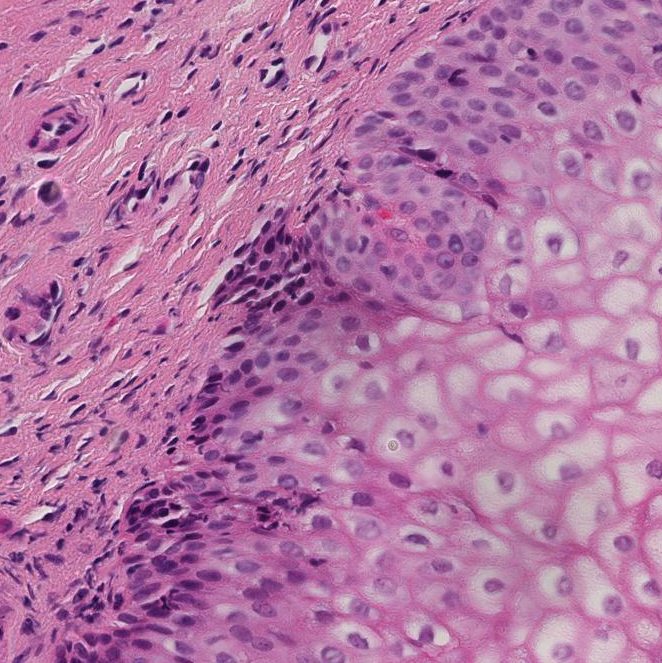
Biopsy of the uterine cervix.
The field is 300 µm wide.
Benign.